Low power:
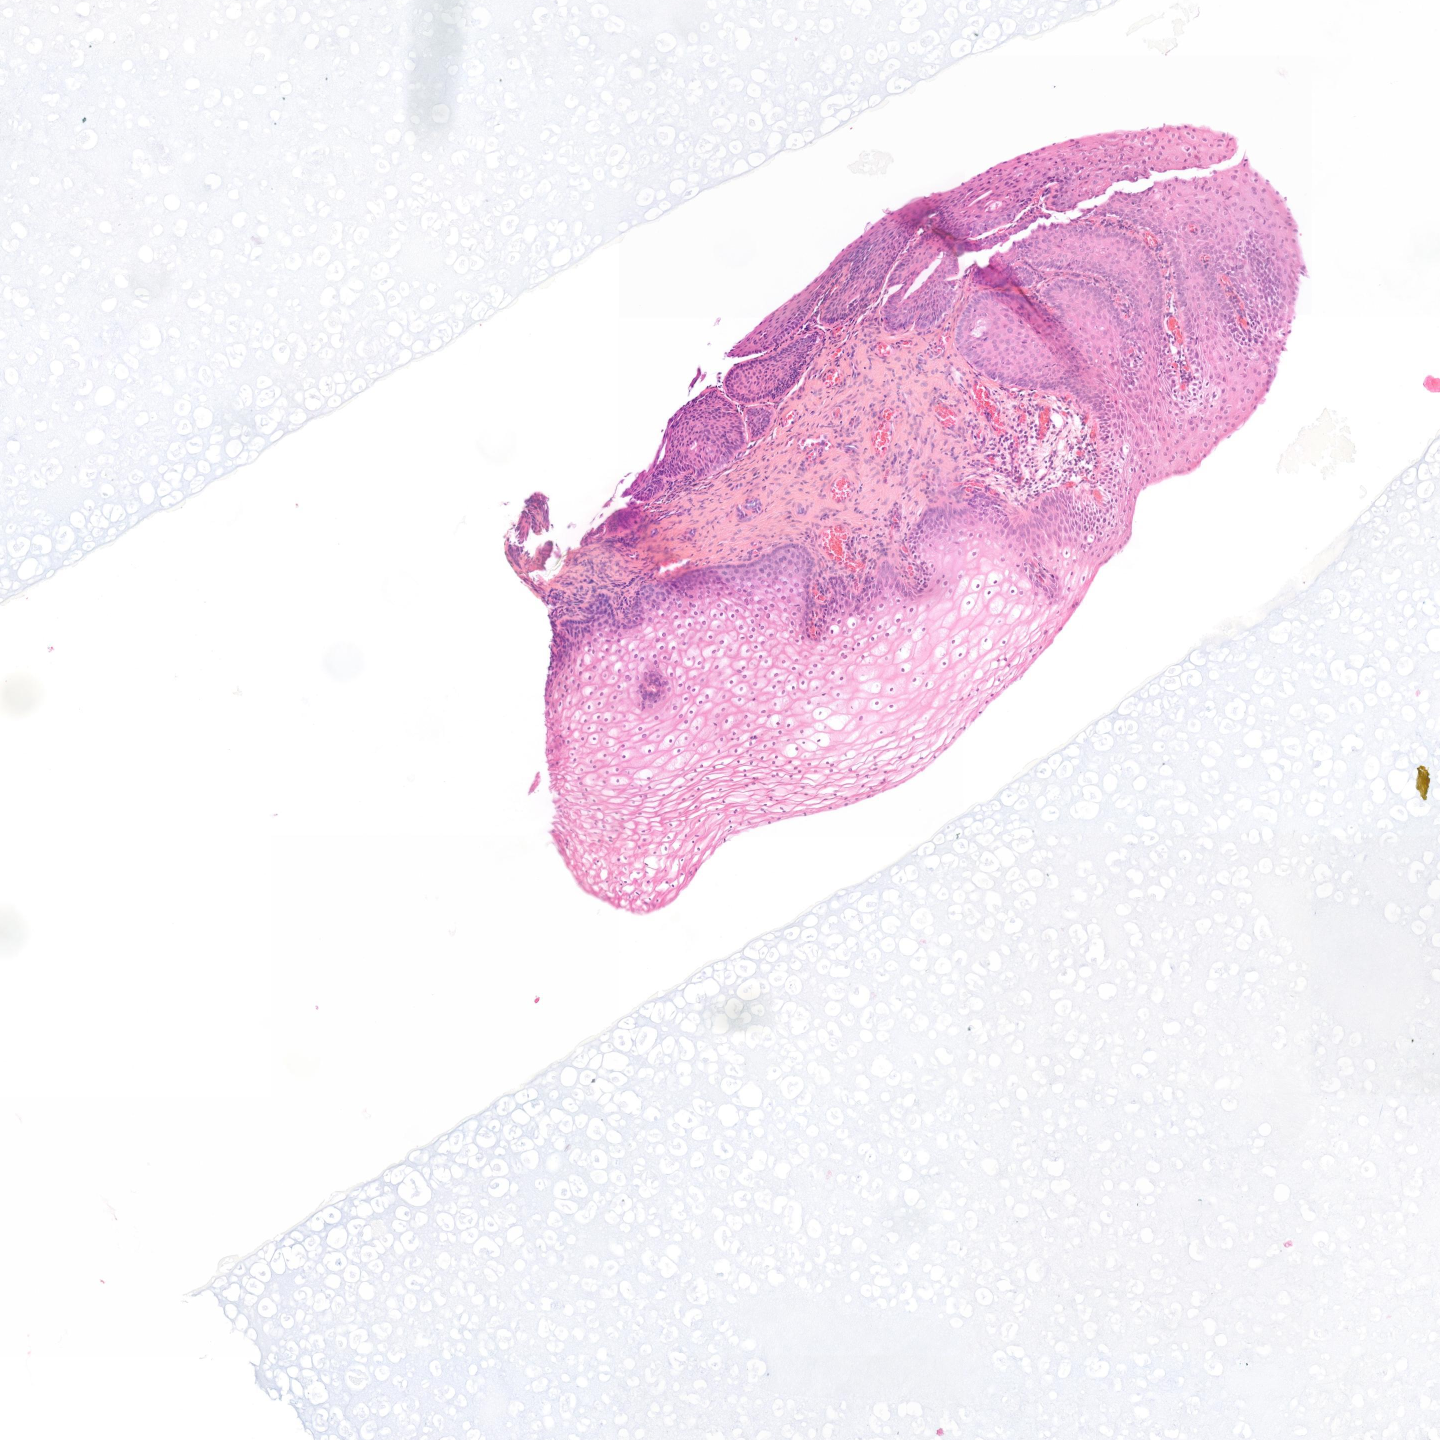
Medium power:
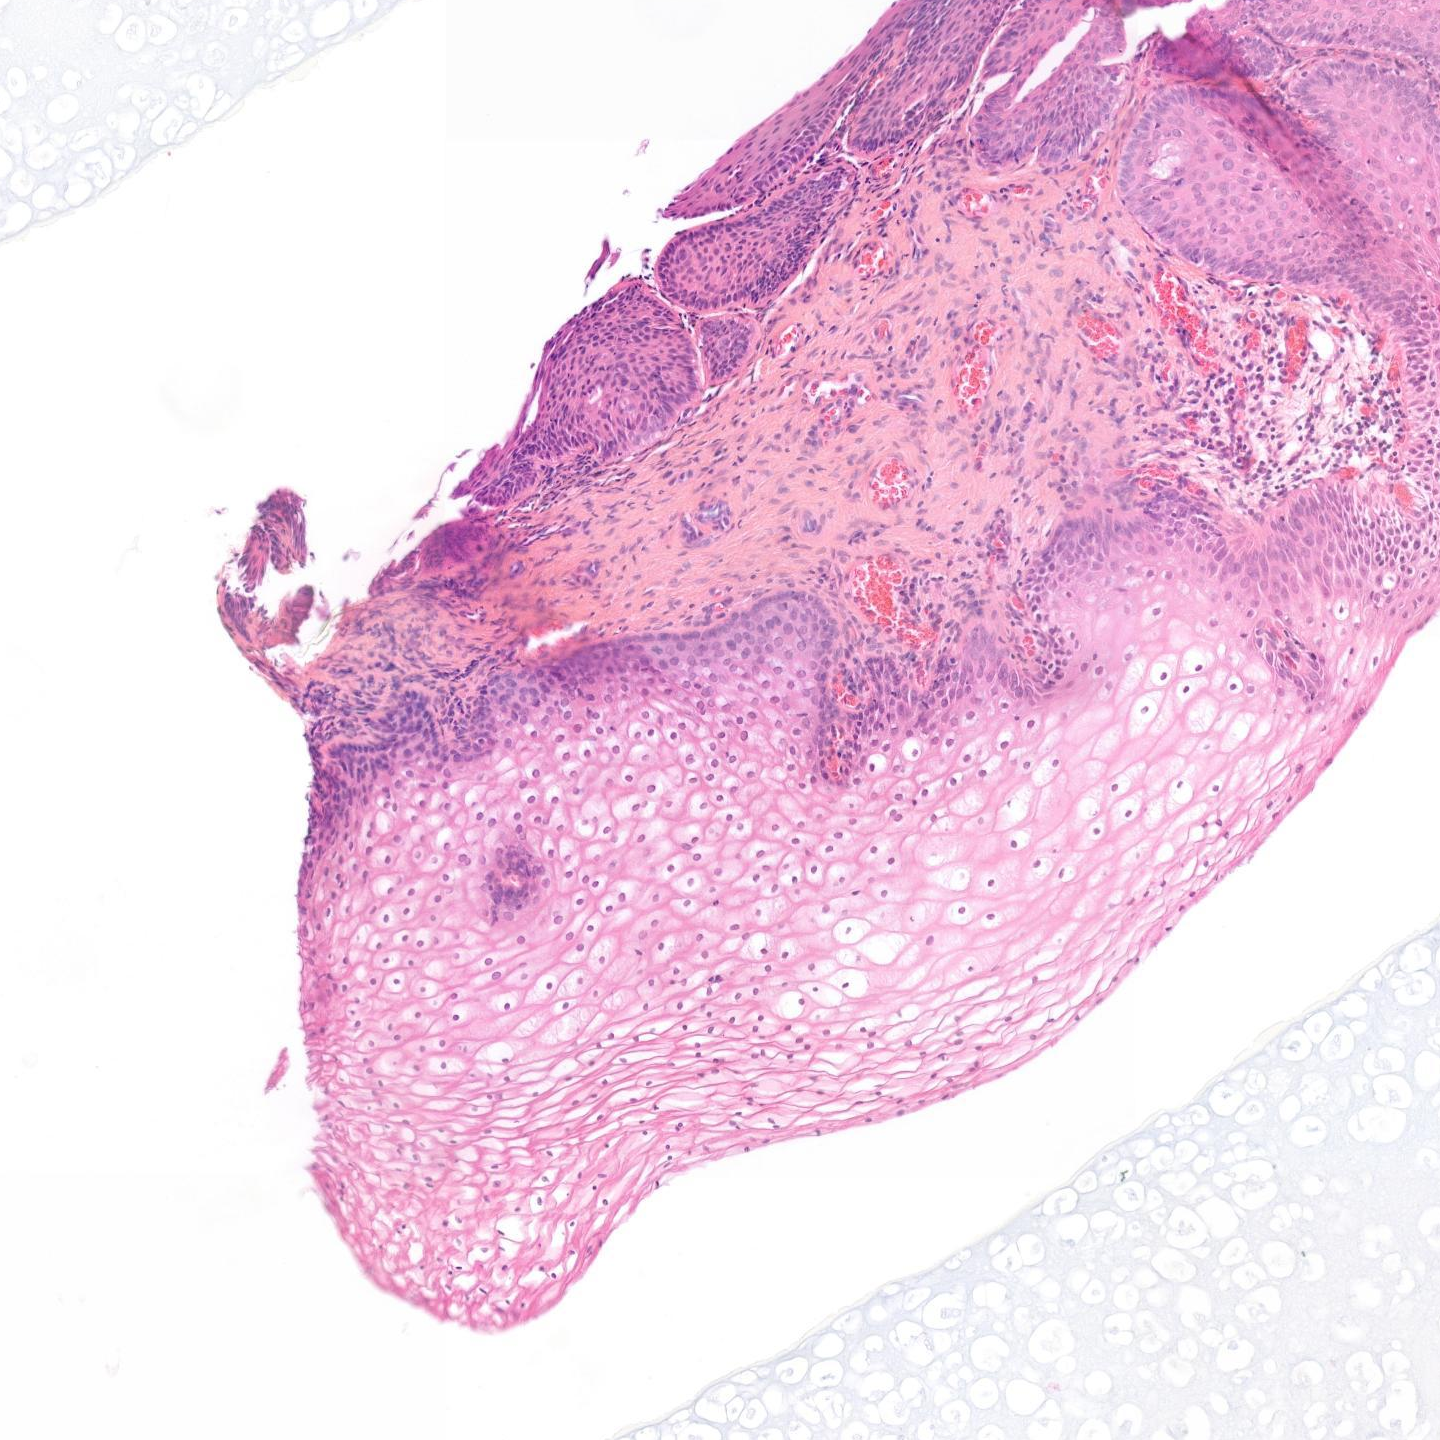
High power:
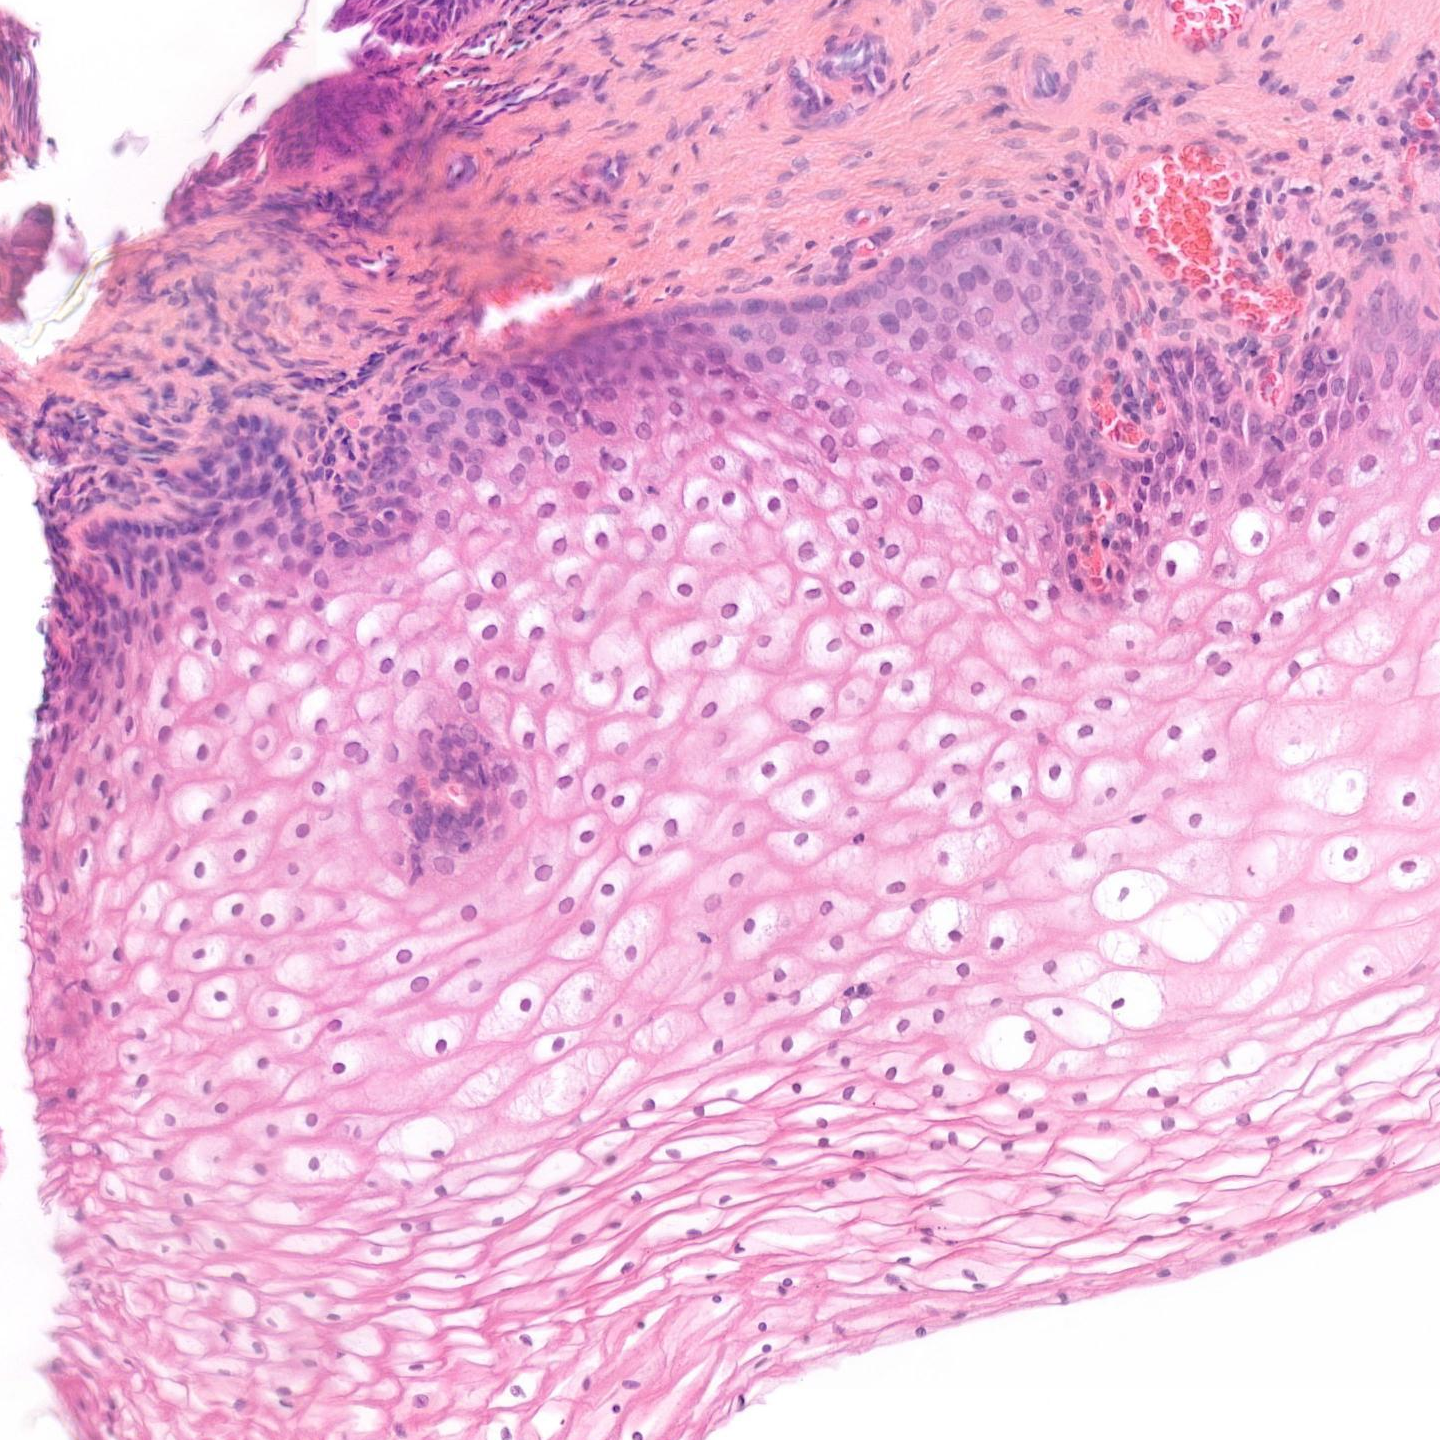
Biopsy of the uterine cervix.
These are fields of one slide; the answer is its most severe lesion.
Slide grade: benign (normal or subnormal).